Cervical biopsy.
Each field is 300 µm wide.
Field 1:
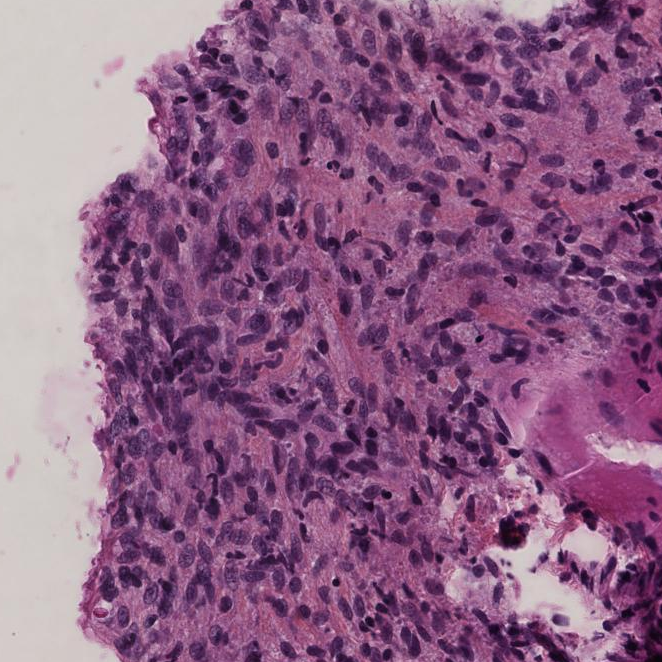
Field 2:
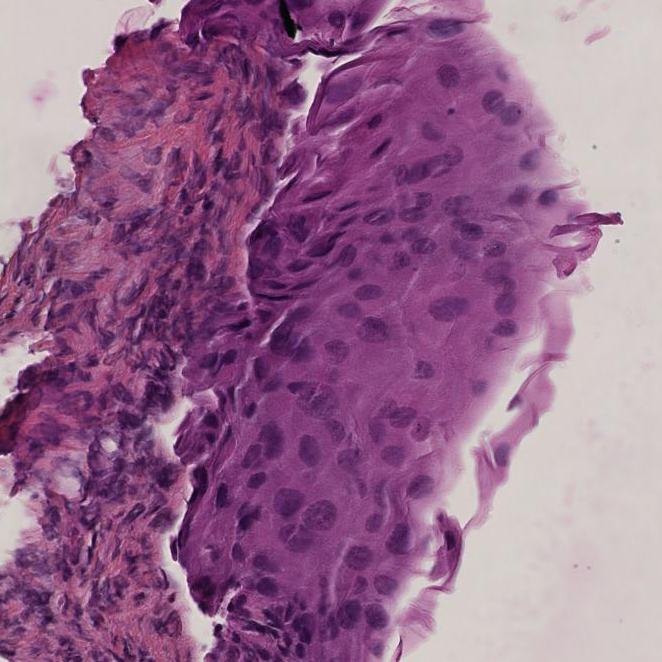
Field 1: HSIL (high-grade squamous intraepithelial lesion).
Field 2: HSIL (high-grade squamous intraepithelial lesion).